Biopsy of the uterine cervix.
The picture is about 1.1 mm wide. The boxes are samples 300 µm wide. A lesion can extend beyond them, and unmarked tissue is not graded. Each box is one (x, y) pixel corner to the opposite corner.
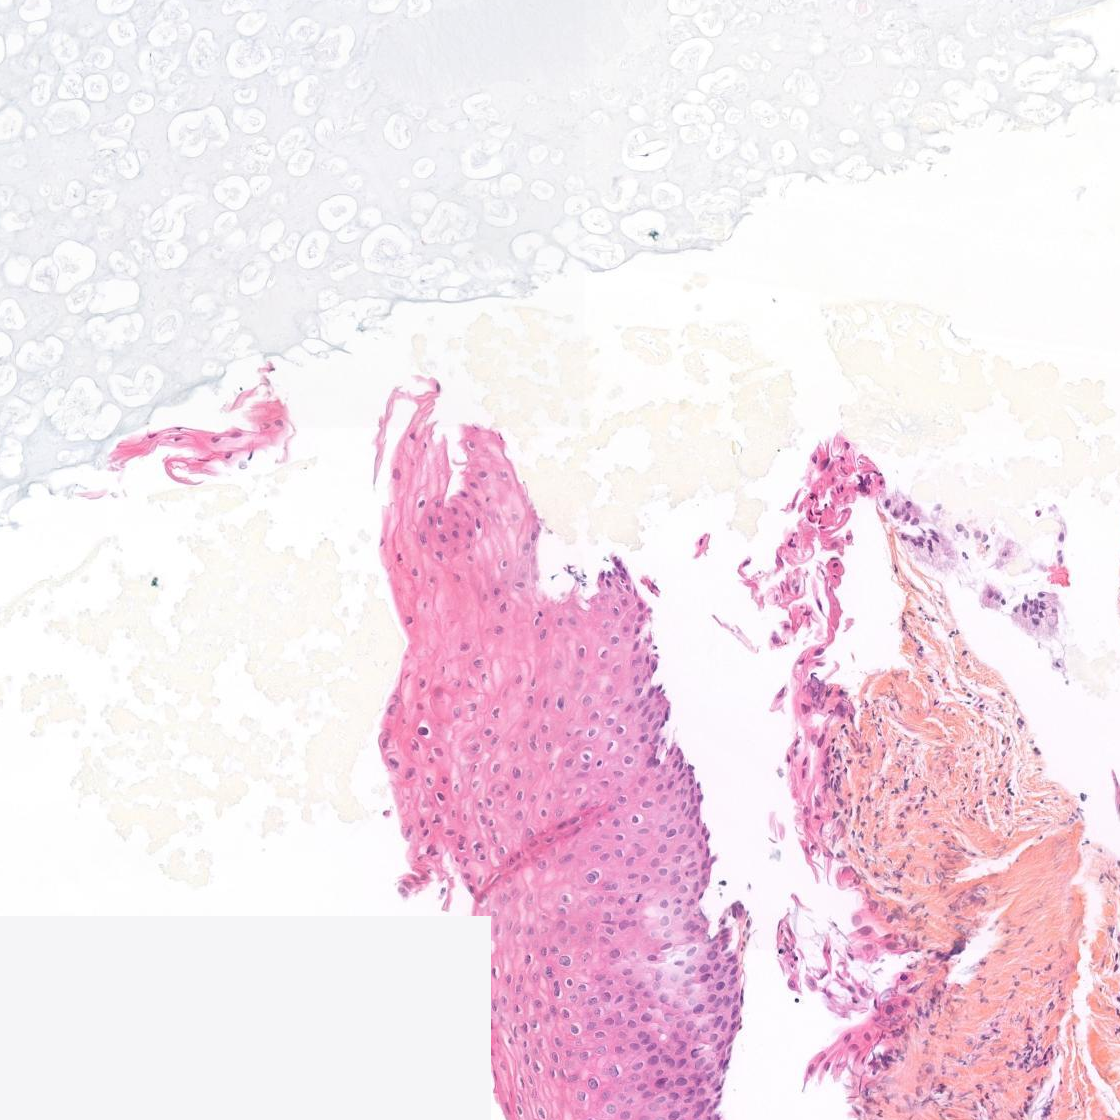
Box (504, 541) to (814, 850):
LSIL (low-grade squamous intraepithelial lesion).
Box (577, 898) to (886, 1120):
LSIL (low-grade squamous intraepithelial lesion).